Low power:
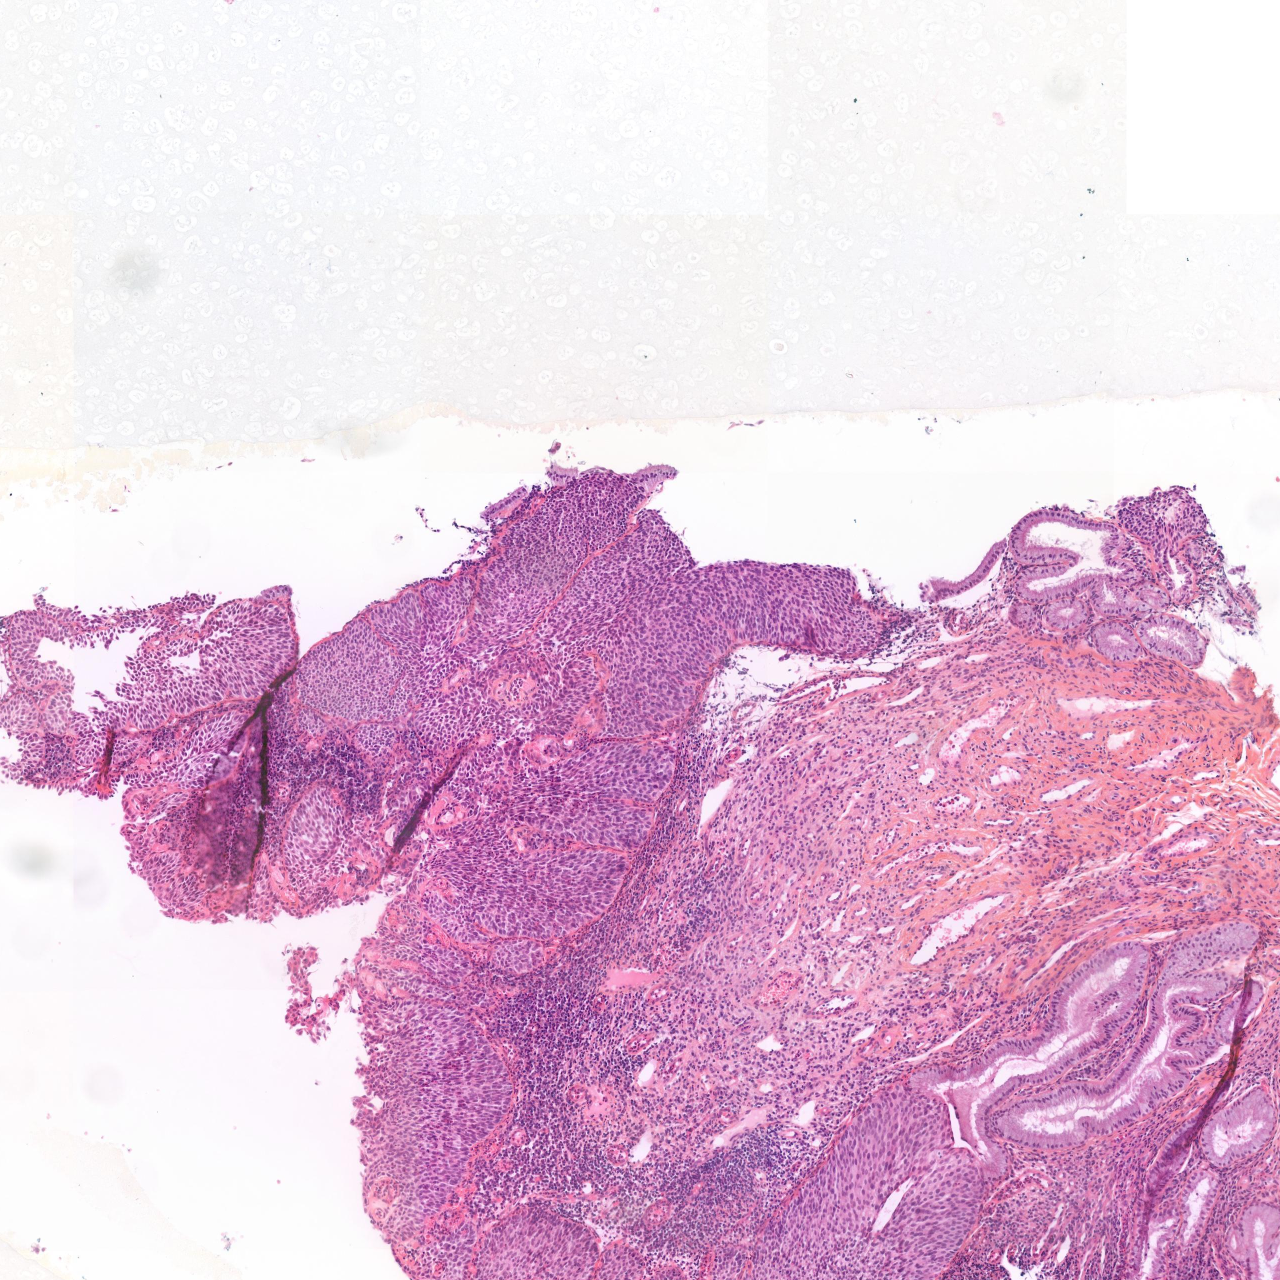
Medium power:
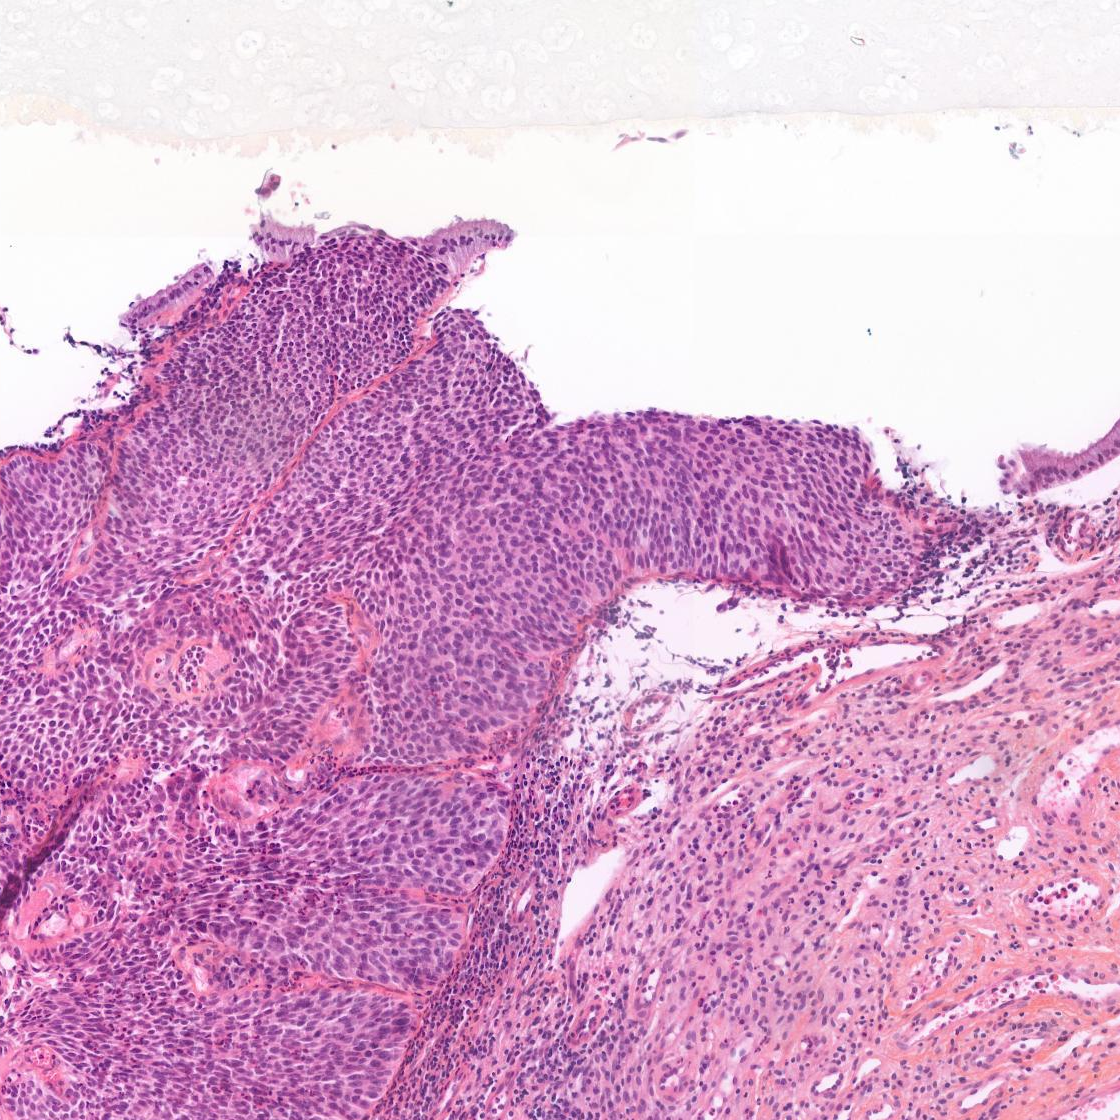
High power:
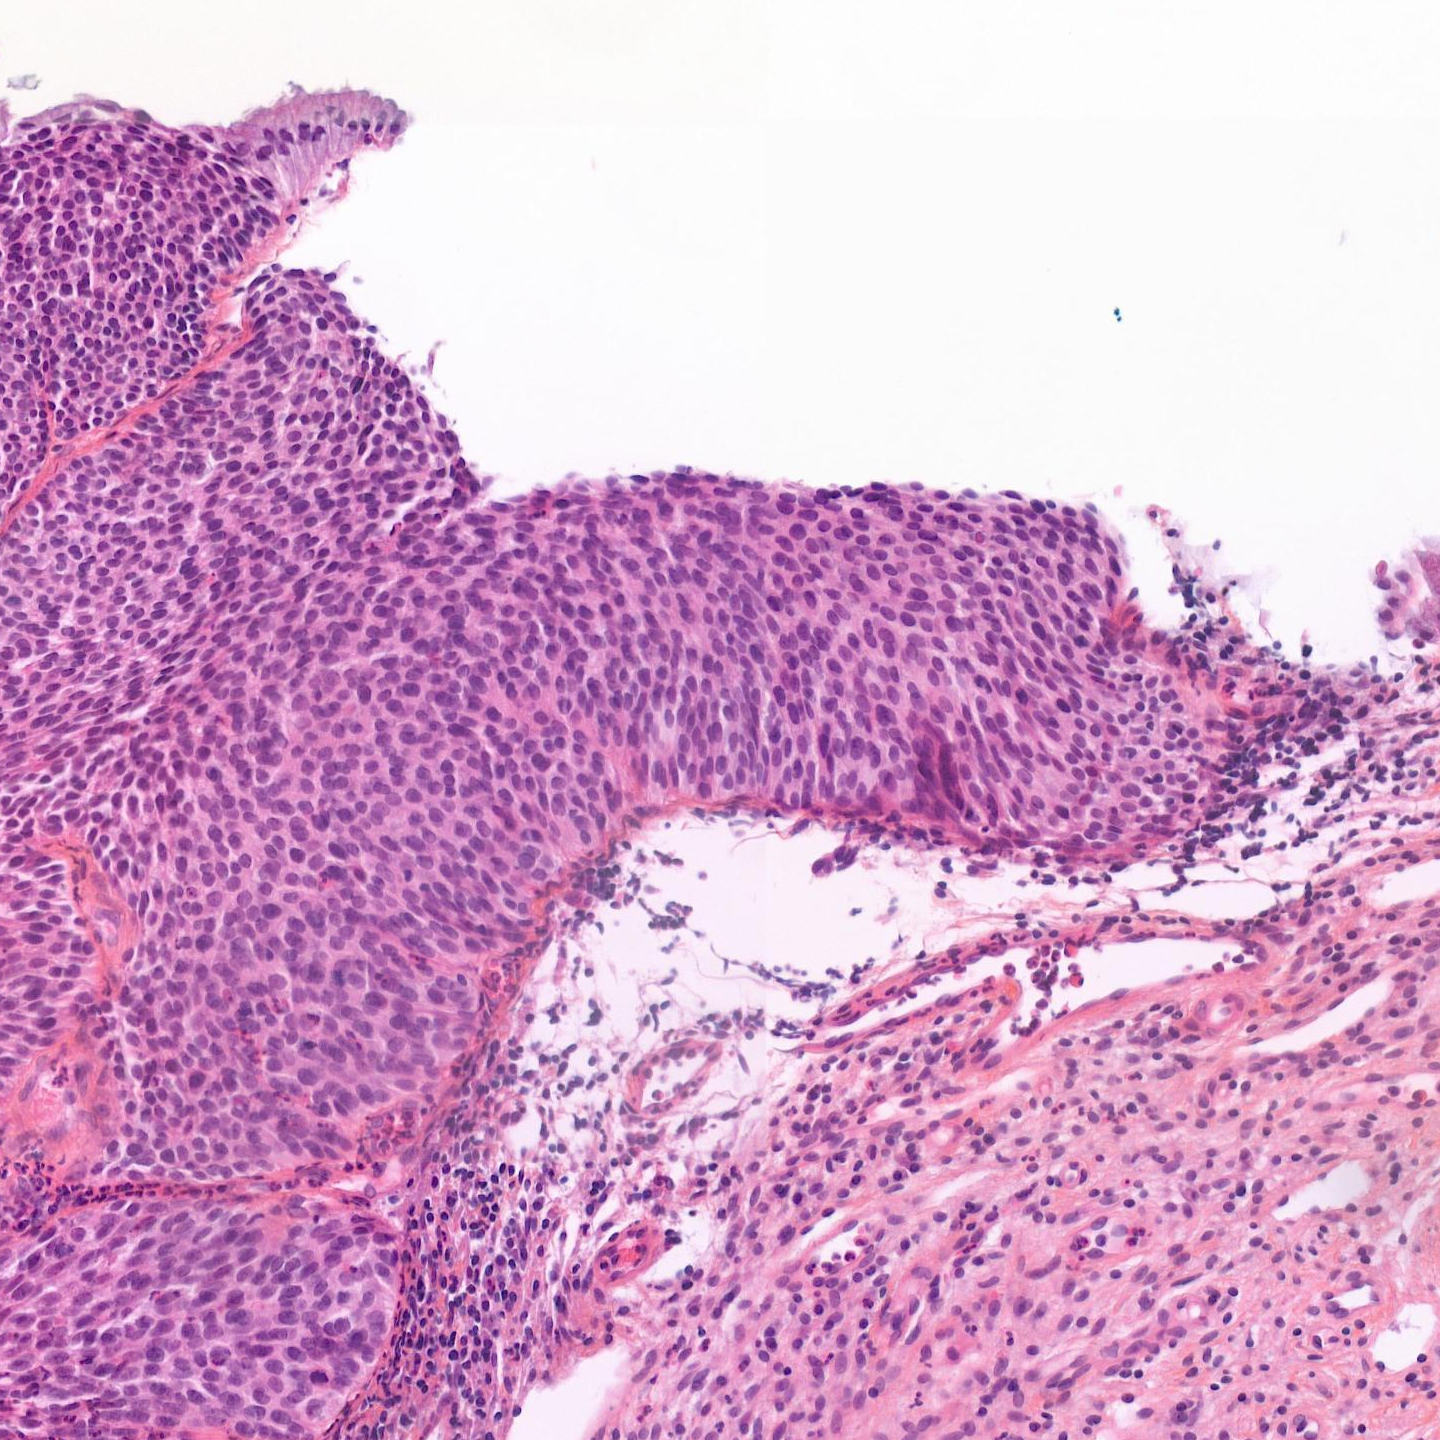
Biopsy of the uterine cervix.
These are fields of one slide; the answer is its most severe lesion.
Most severe finding on the slide: high-grade squamous intraepithelial lesion.